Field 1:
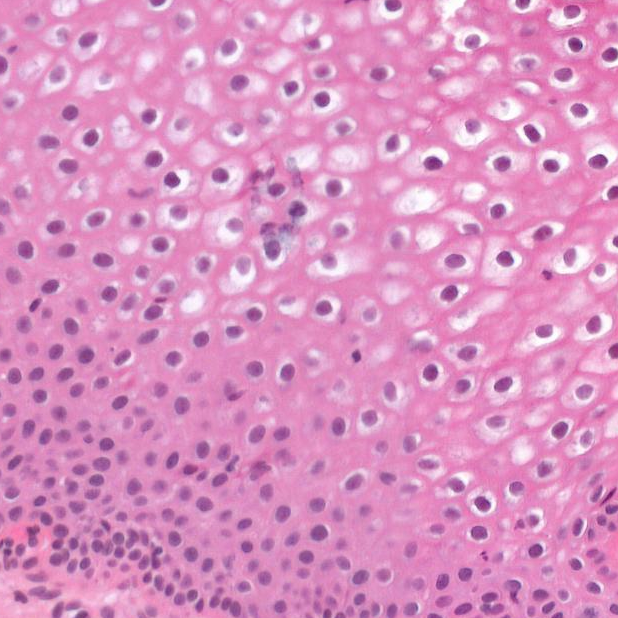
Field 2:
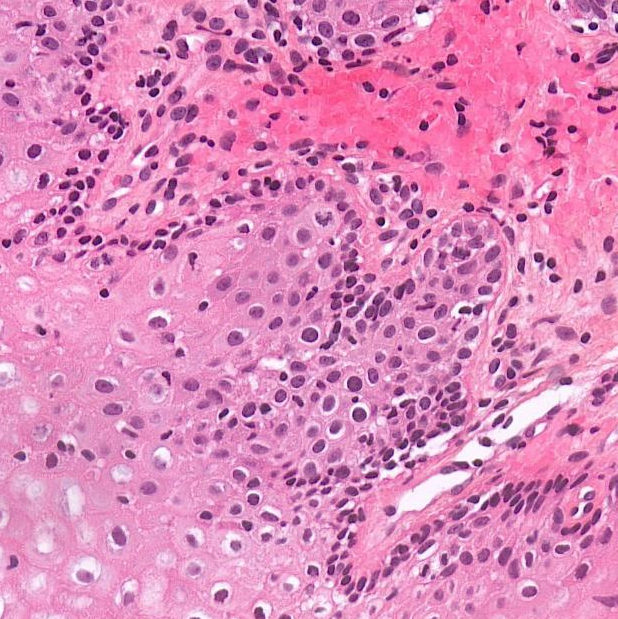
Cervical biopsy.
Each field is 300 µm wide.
Field 1: benign (normal or subnormal).
Field 2: benign (normal or subnormal).